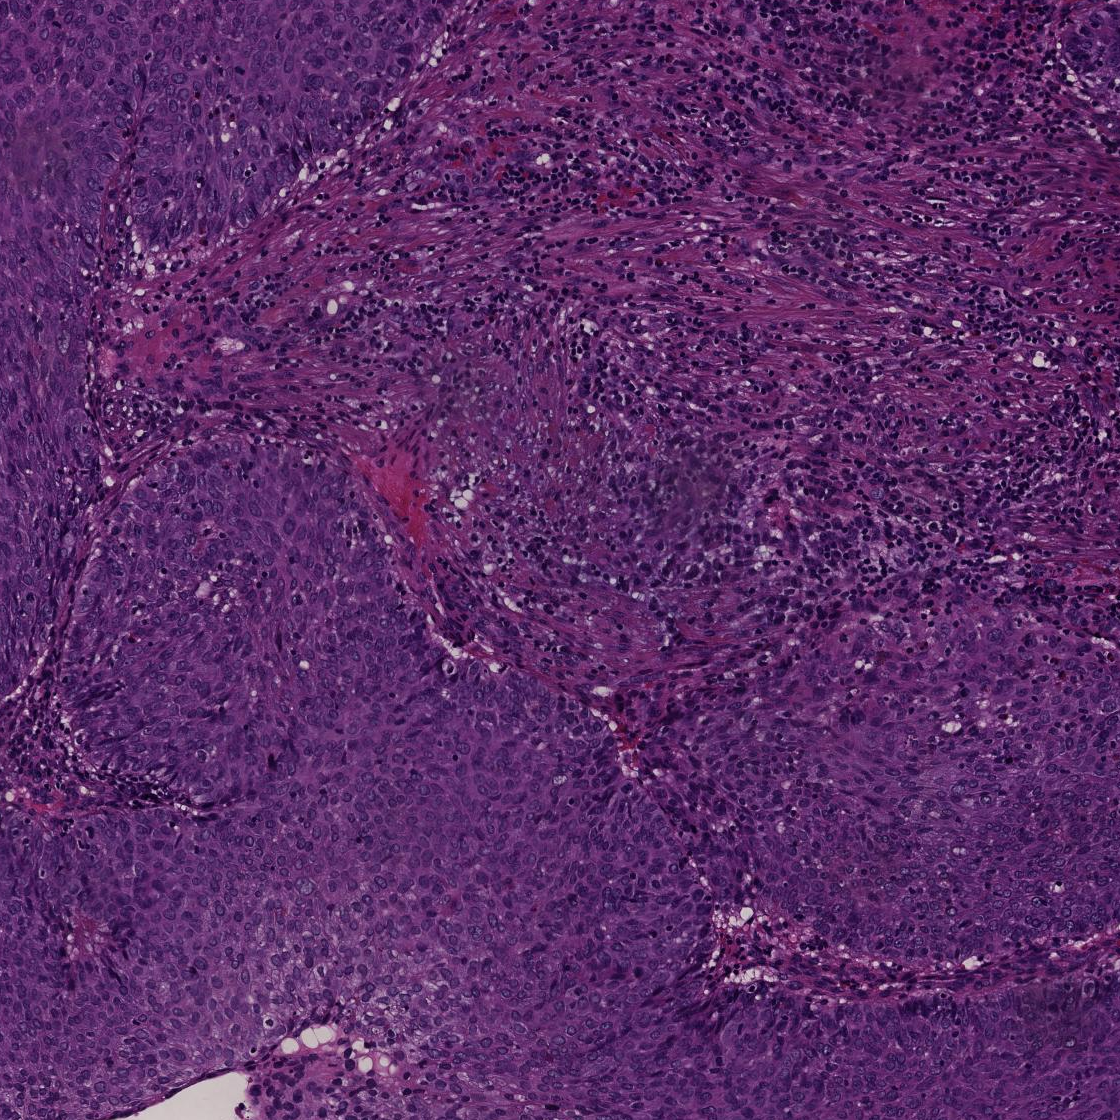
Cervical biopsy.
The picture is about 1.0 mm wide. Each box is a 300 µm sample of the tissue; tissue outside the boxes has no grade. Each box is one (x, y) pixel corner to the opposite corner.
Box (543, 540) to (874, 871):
Invasive squamous carcinoma.